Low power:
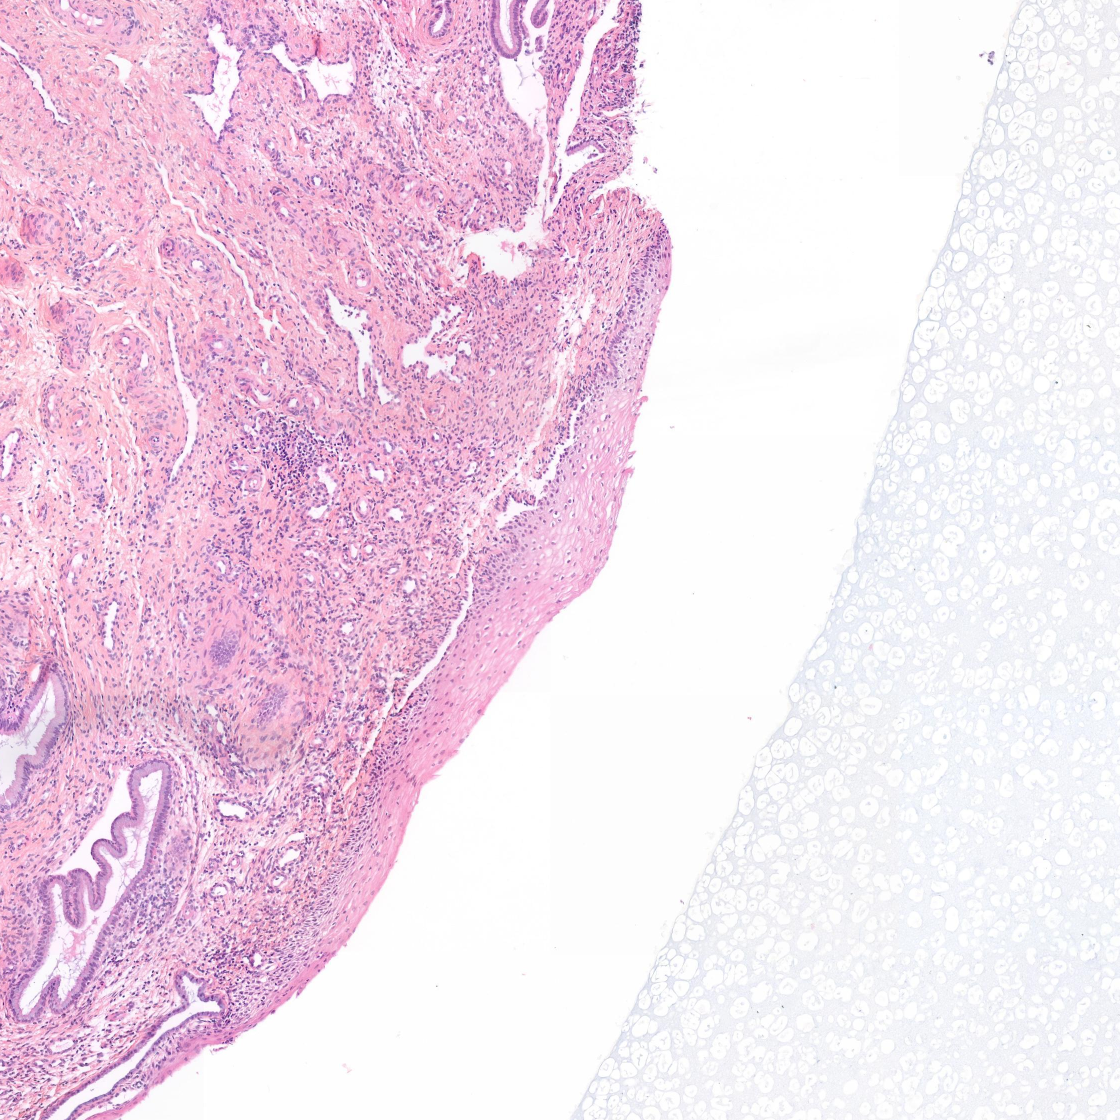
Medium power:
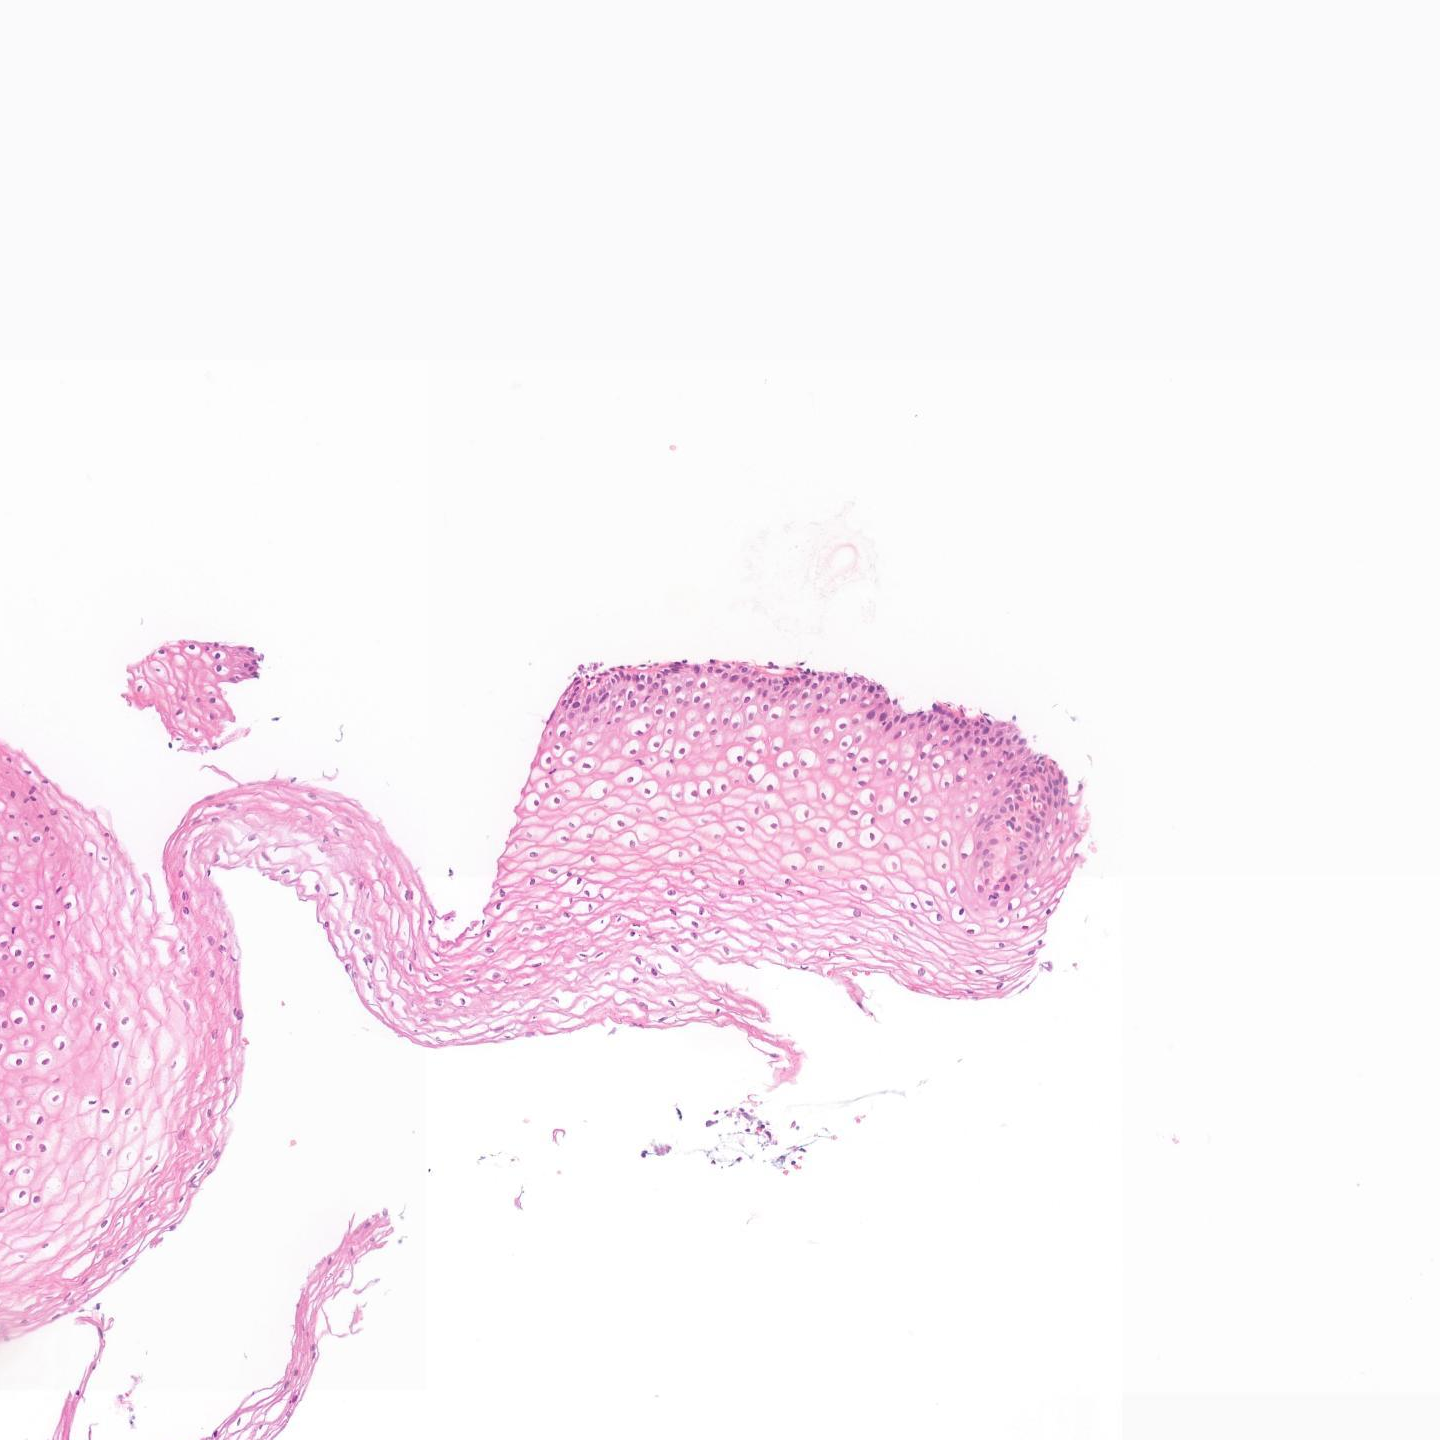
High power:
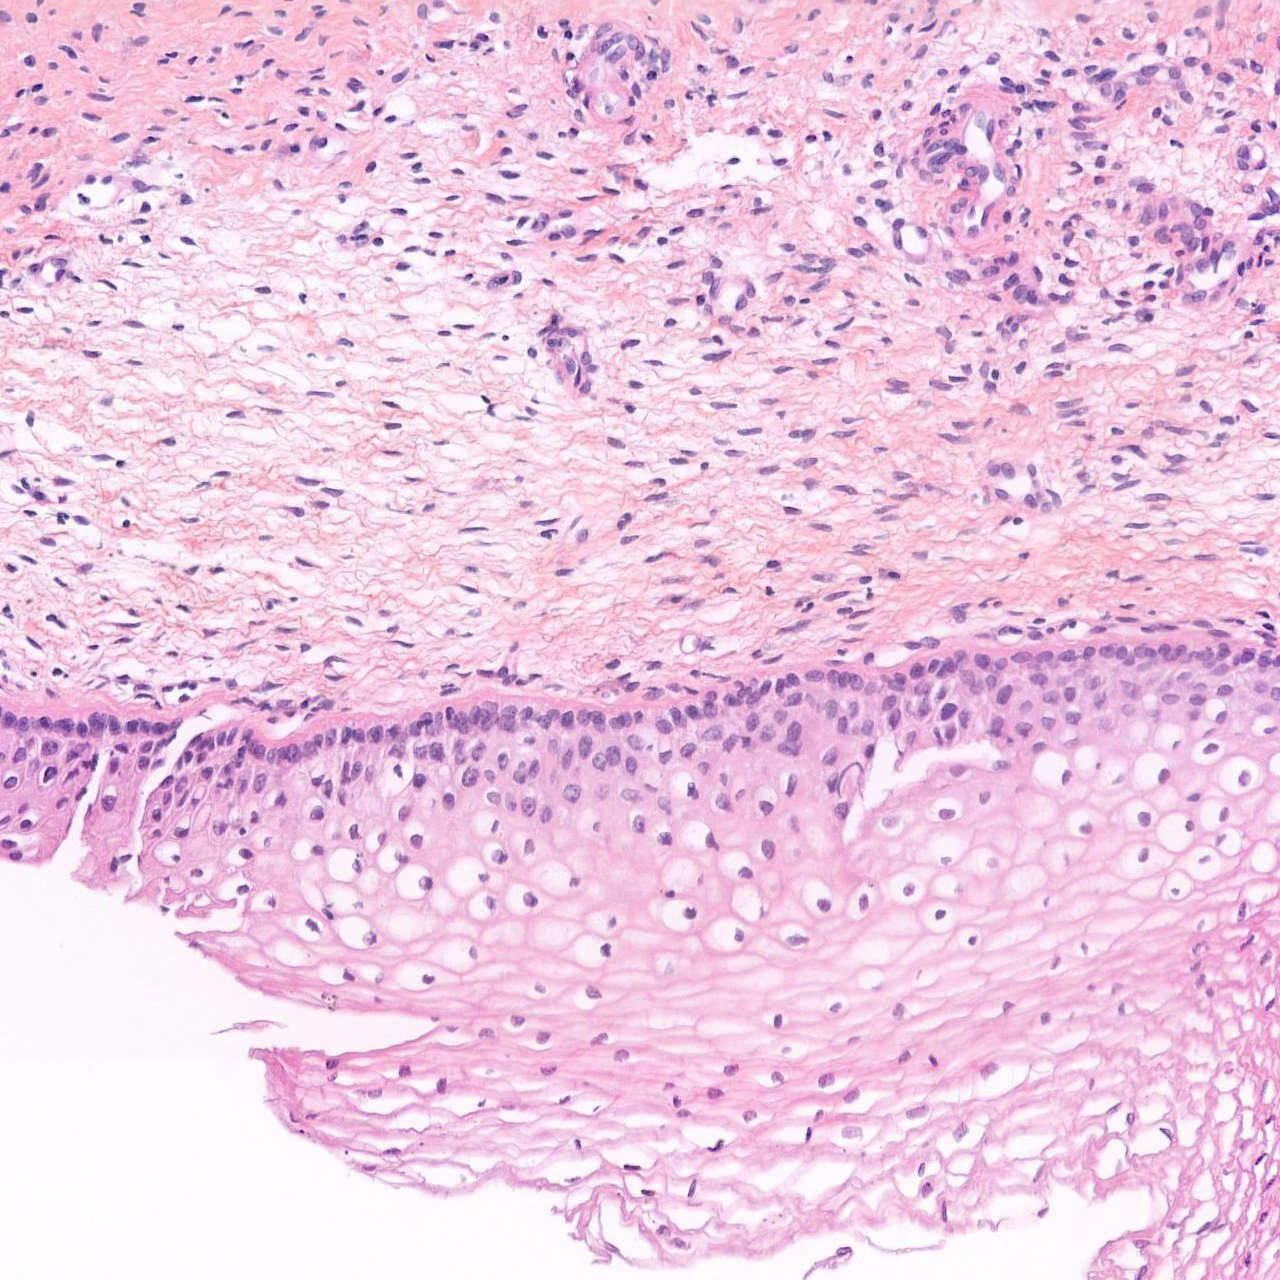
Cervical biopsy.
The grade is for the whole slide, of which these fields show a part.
Most severe finding on the slide: benign (normal or subnormal).